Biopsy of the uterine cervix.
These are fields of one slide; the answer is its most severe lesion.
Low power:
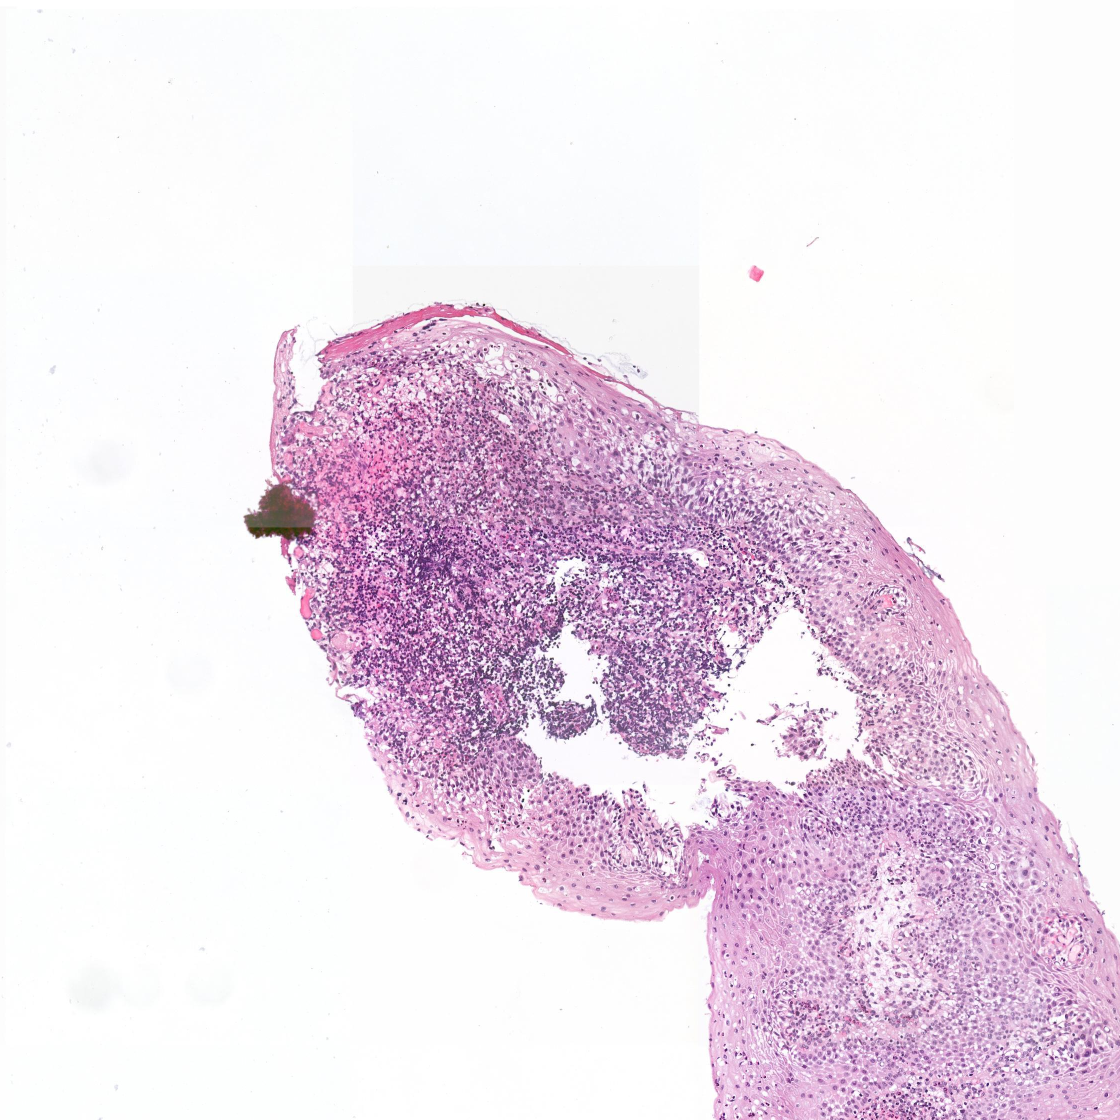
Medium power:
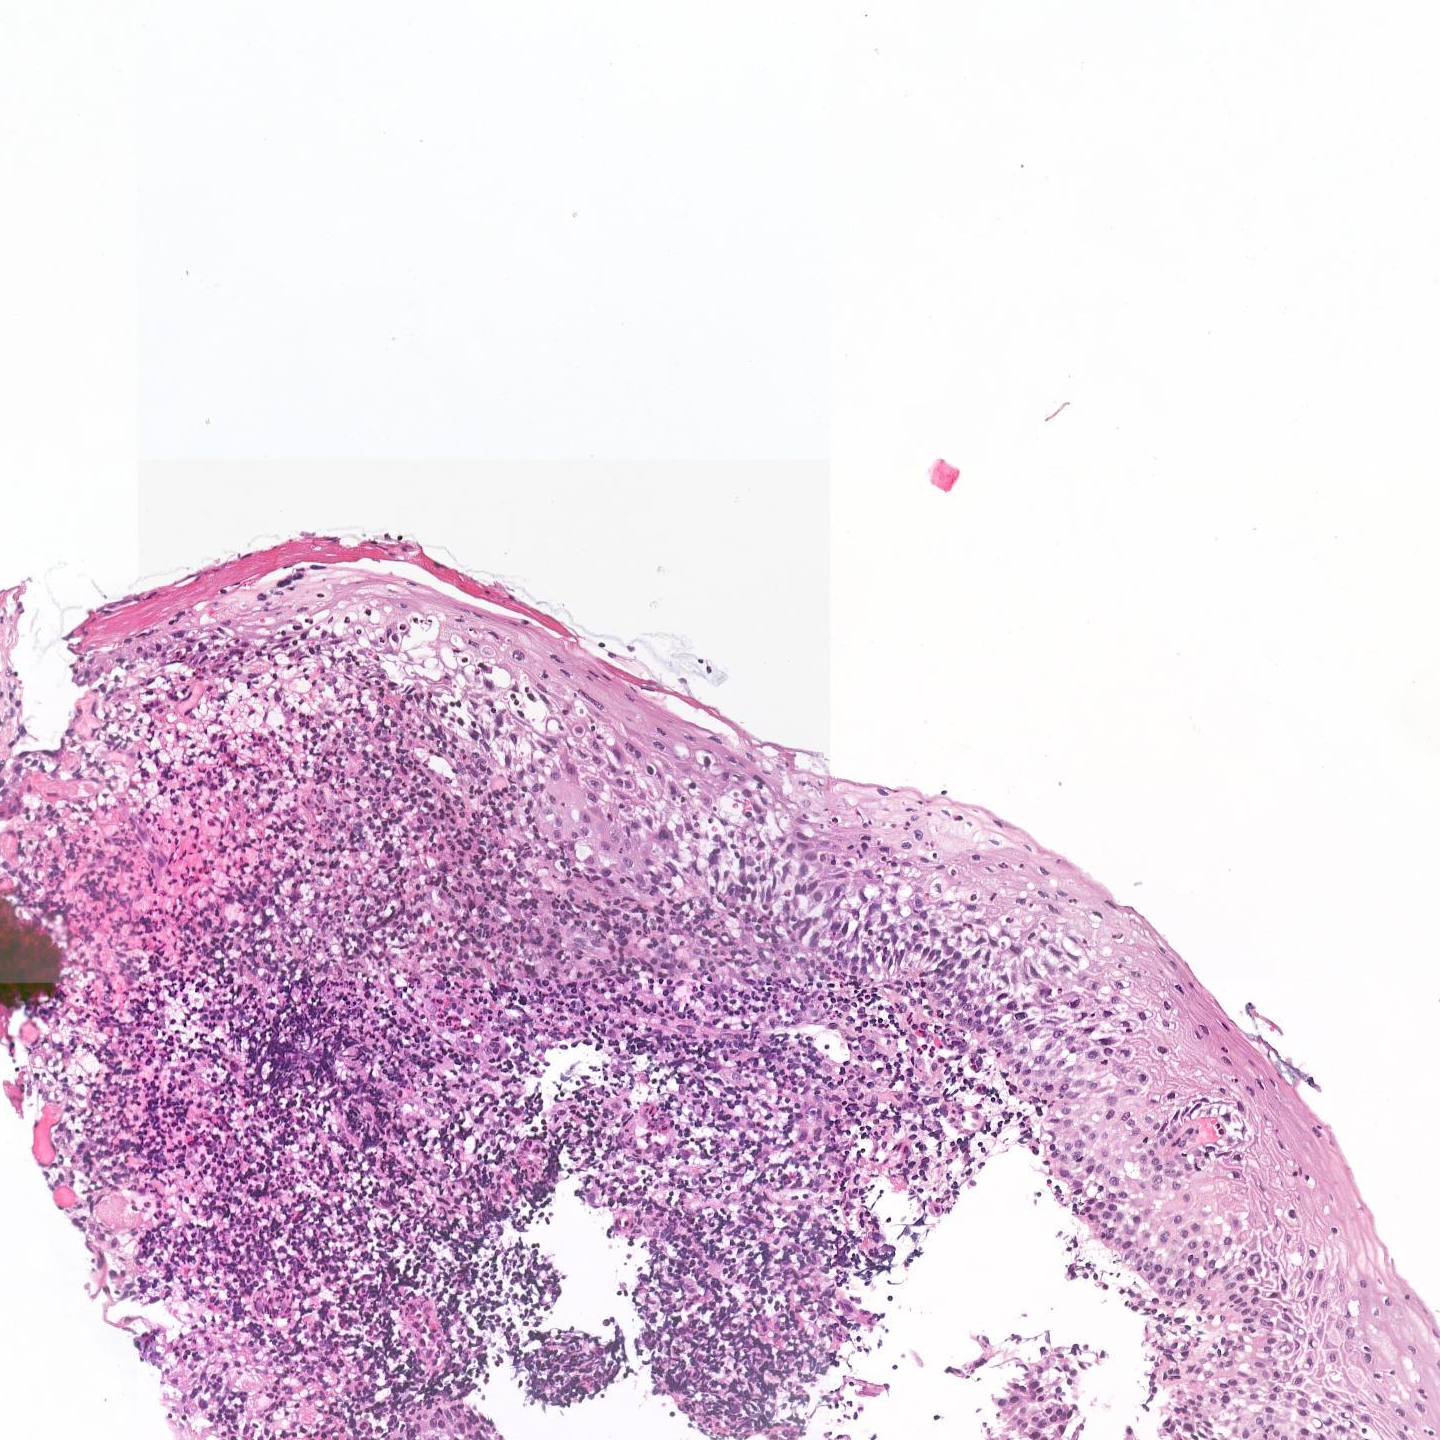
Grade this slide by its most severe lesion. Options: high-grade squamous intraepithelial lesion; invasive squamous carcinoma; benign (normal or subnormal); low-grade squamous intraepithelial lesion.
Benign (normal or subnormal).